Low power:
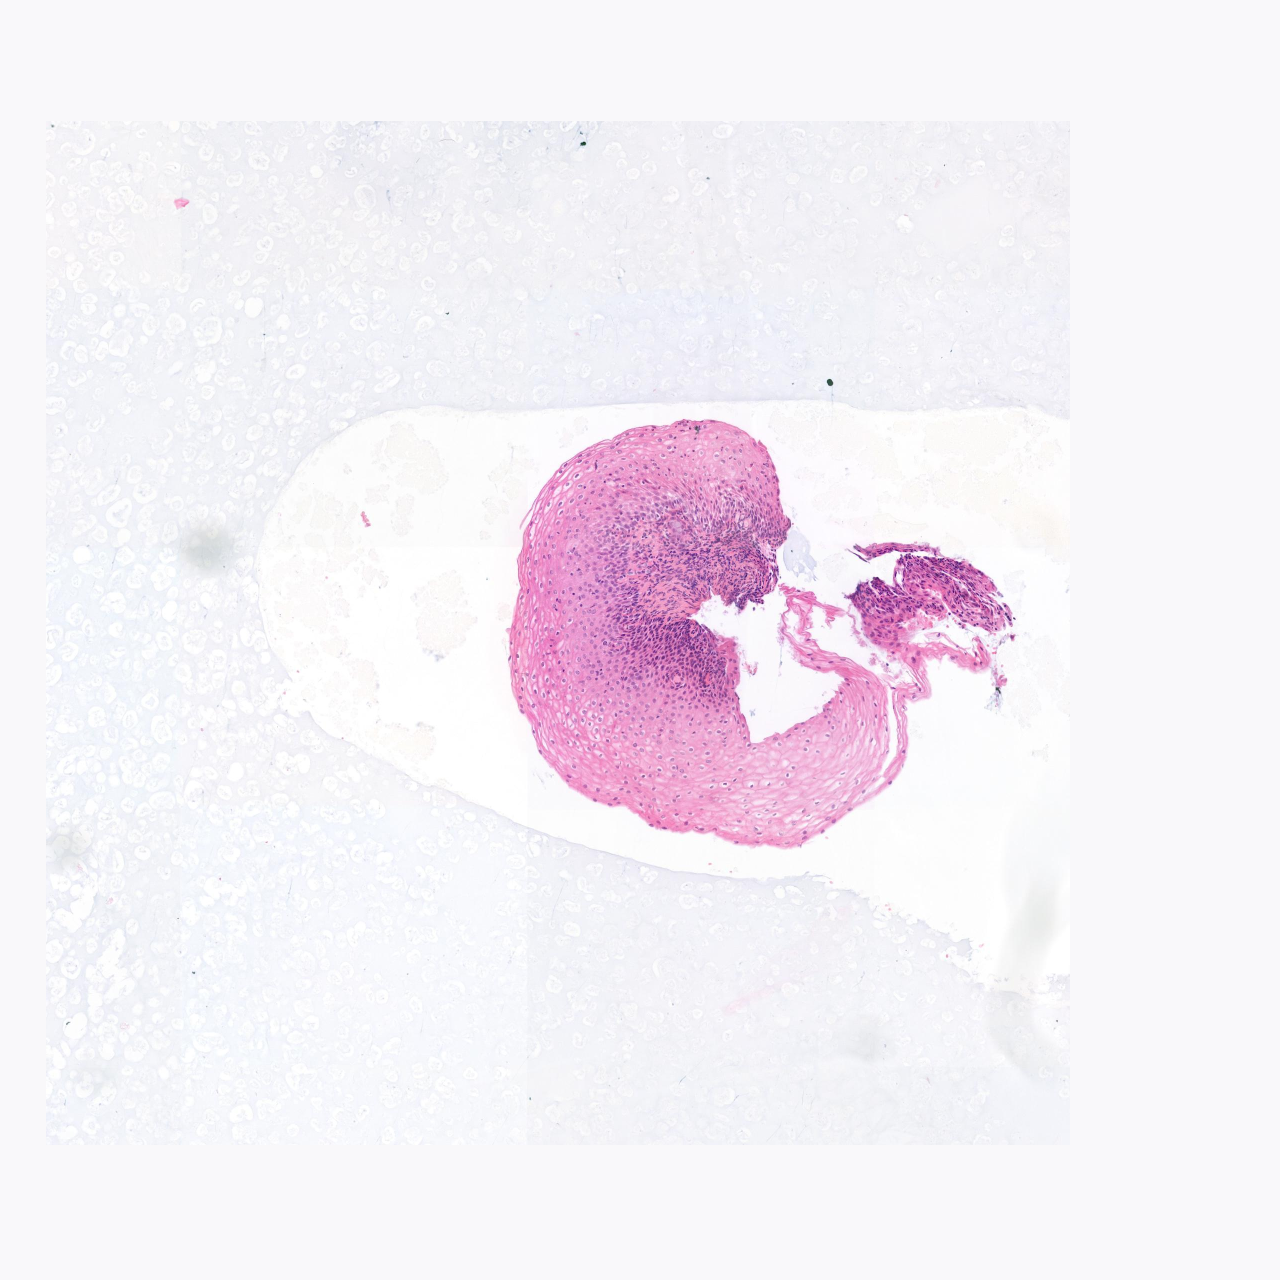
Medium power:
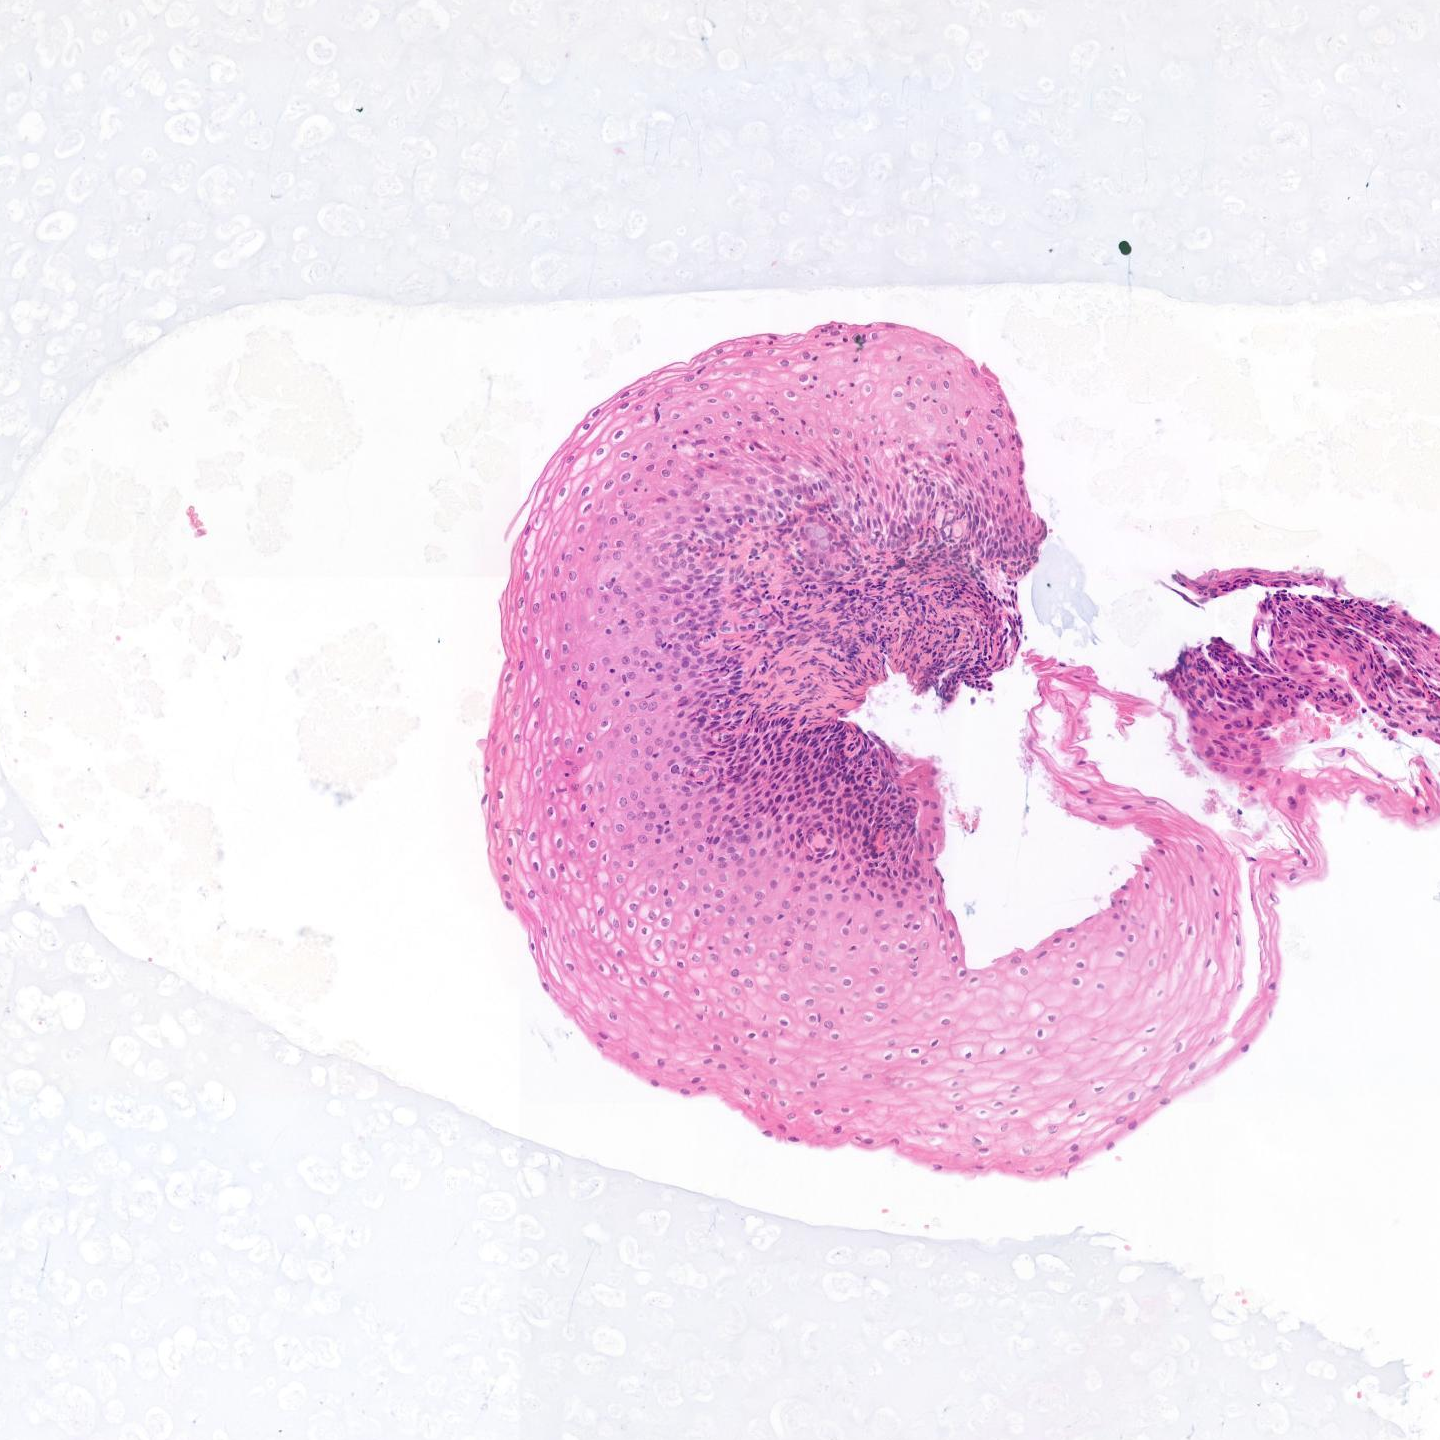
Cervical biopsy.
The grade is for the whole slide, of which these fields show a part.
Slide grade: benign (normal or subnormal).